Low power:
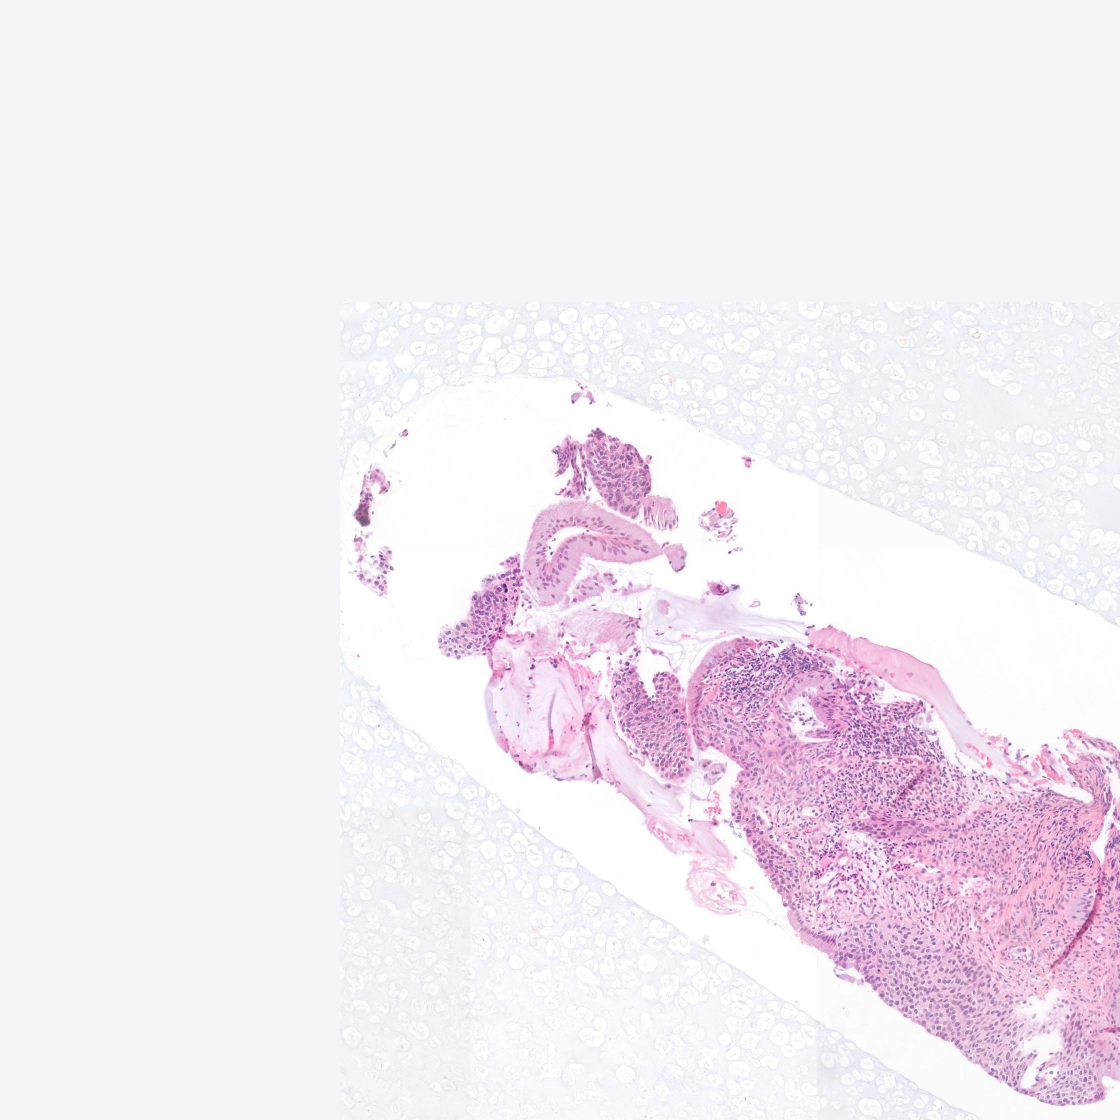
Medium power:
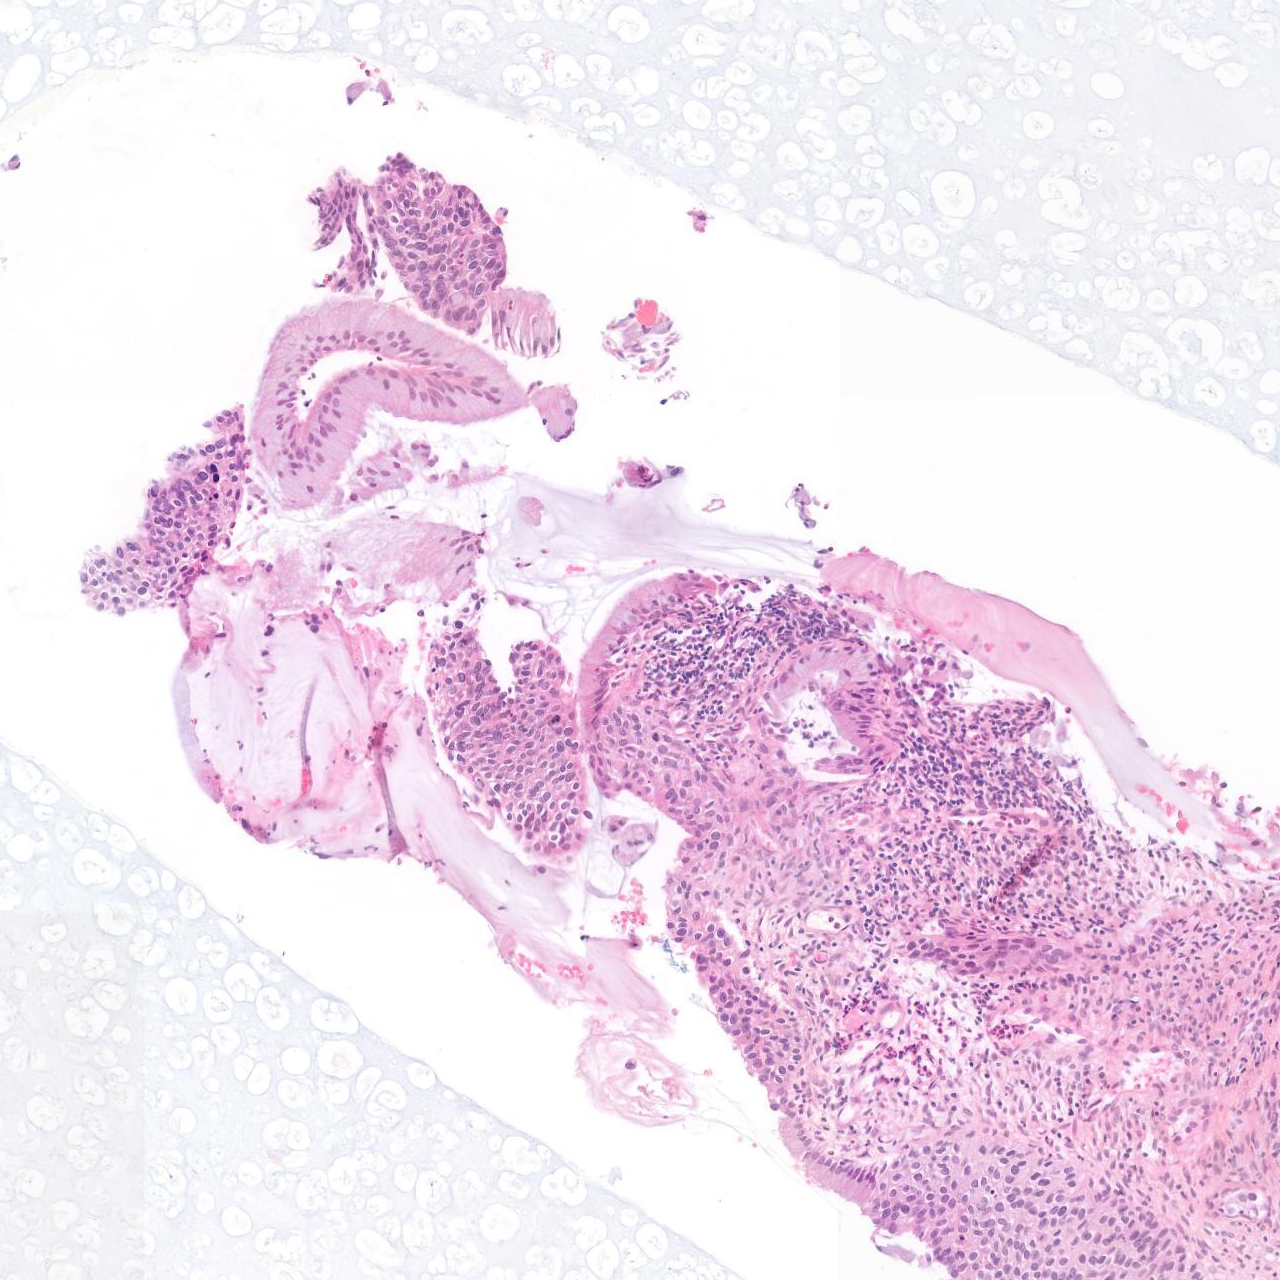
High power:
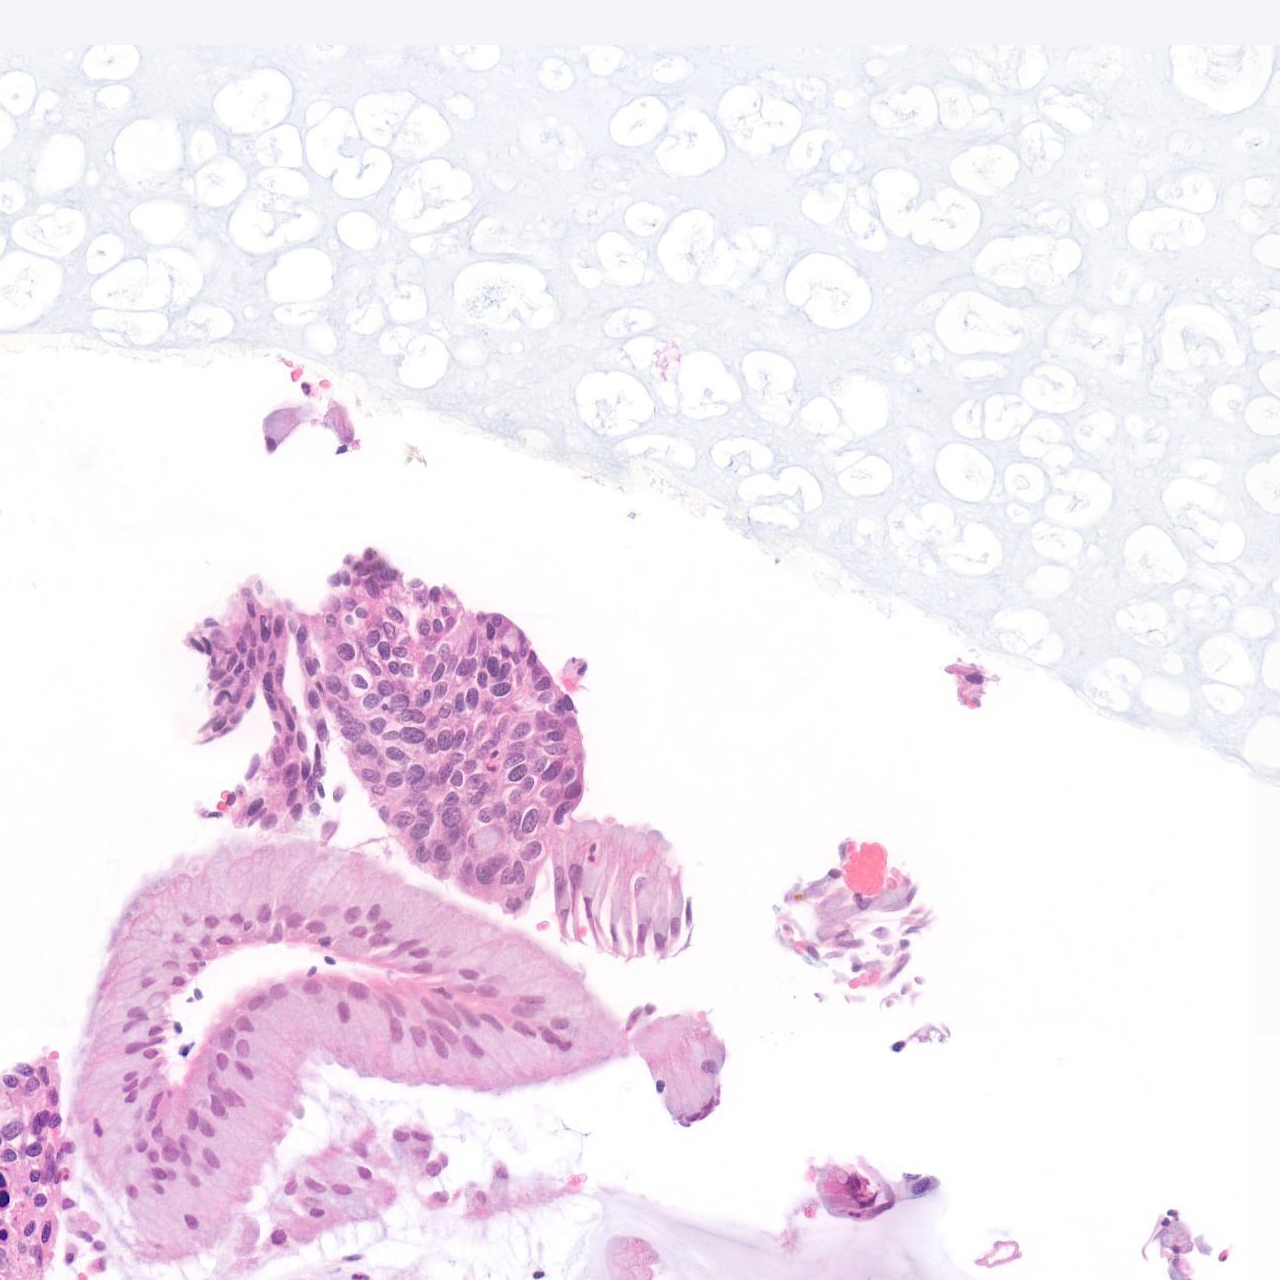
Cervical biopsy.
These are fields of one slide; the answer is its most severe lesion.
Slide grade: high-grade squamous intraepithelial lesion.